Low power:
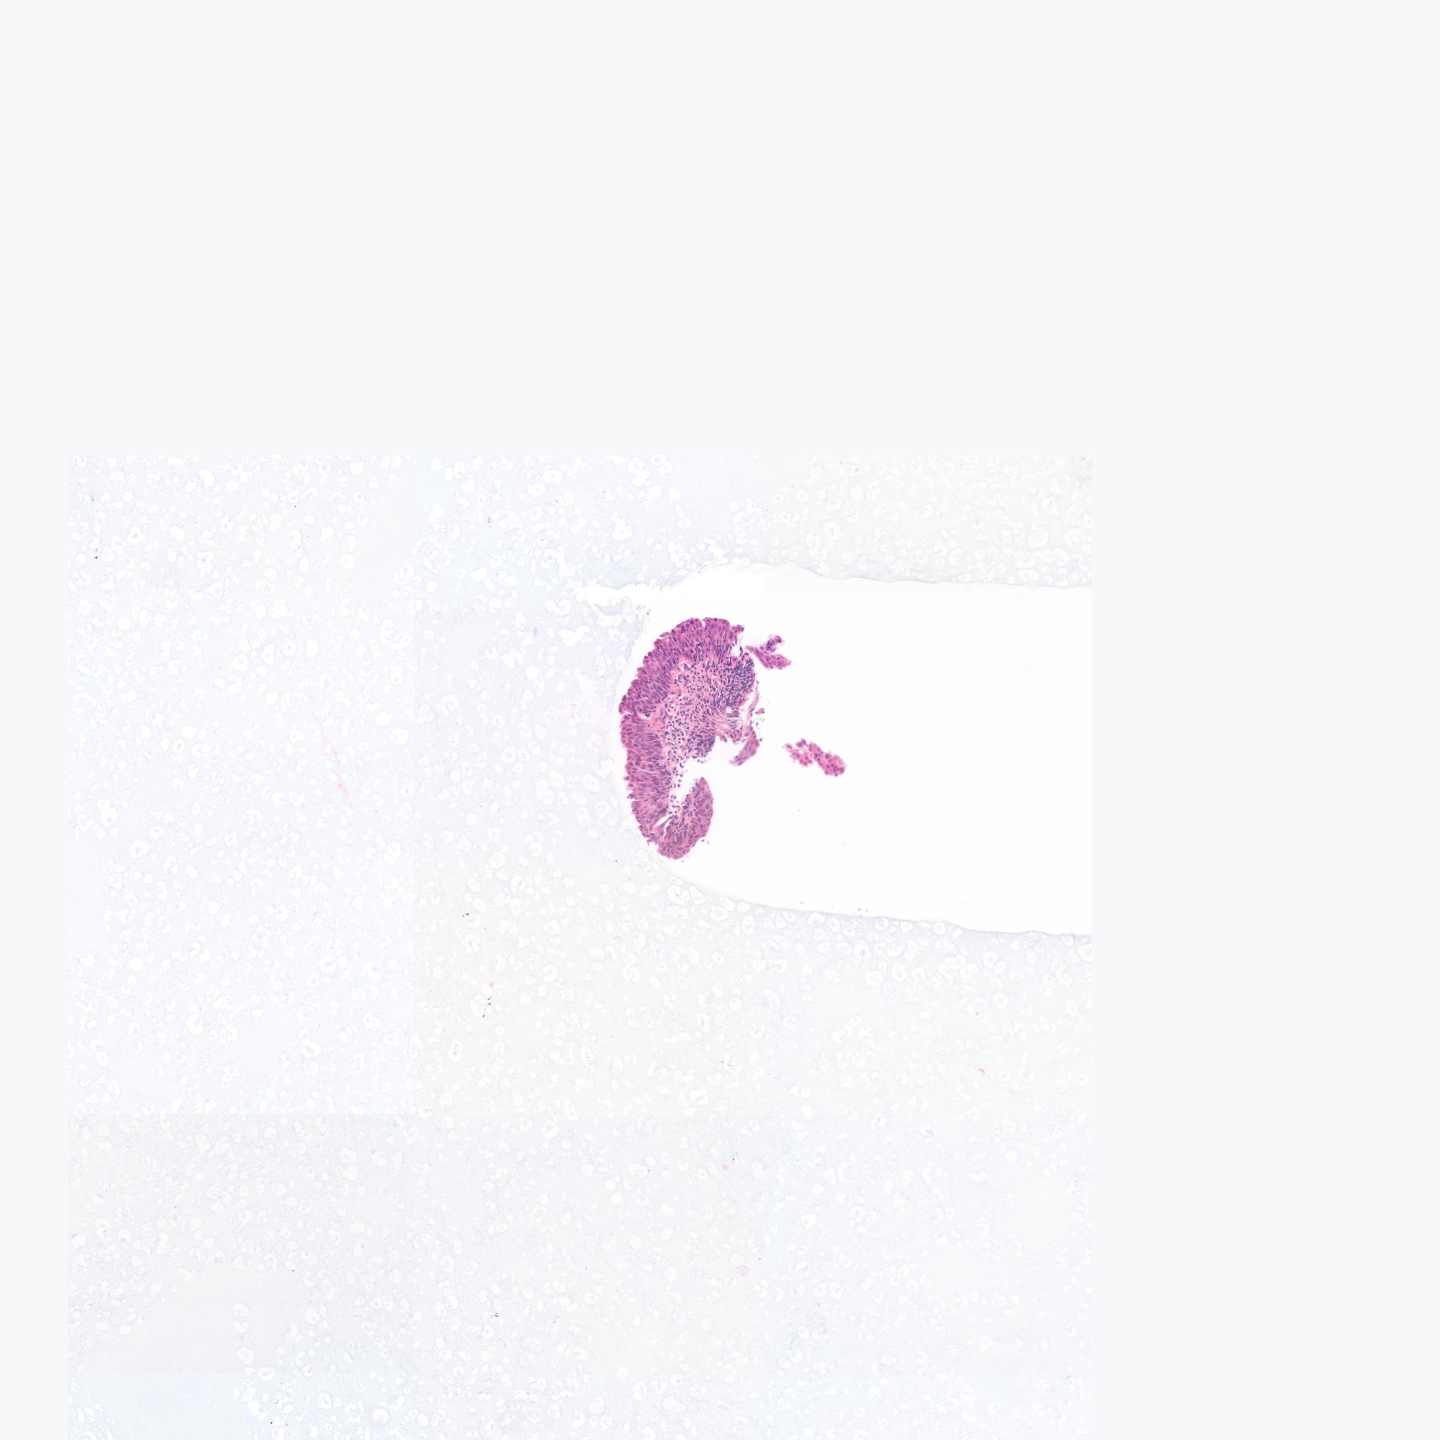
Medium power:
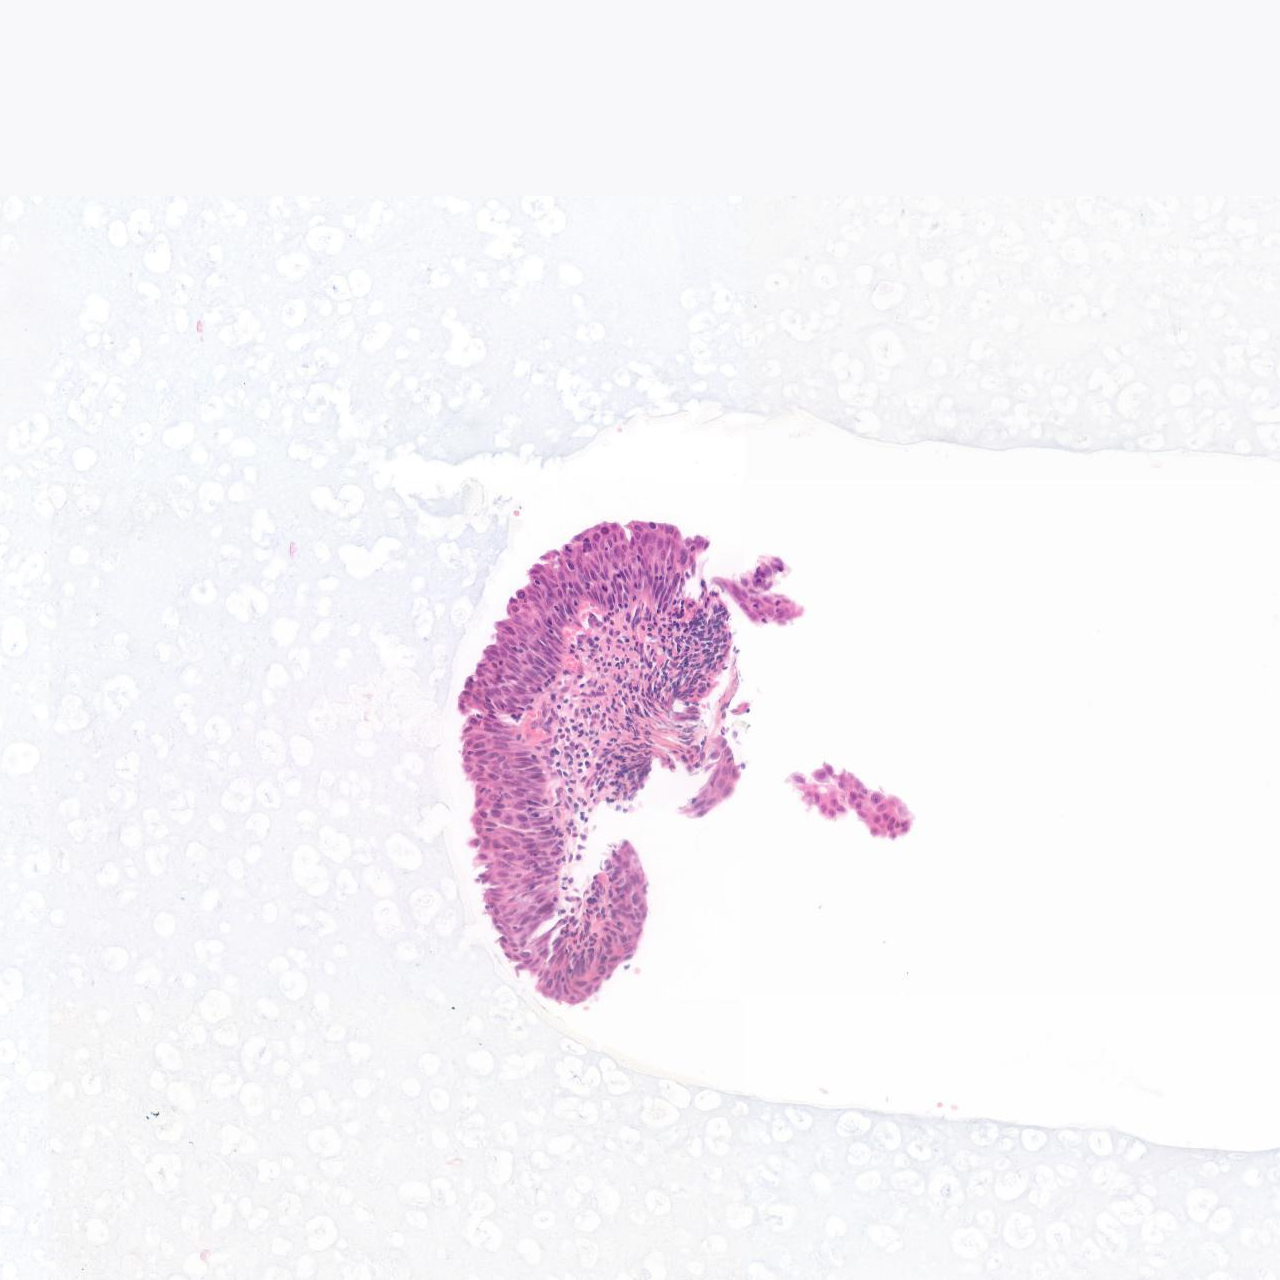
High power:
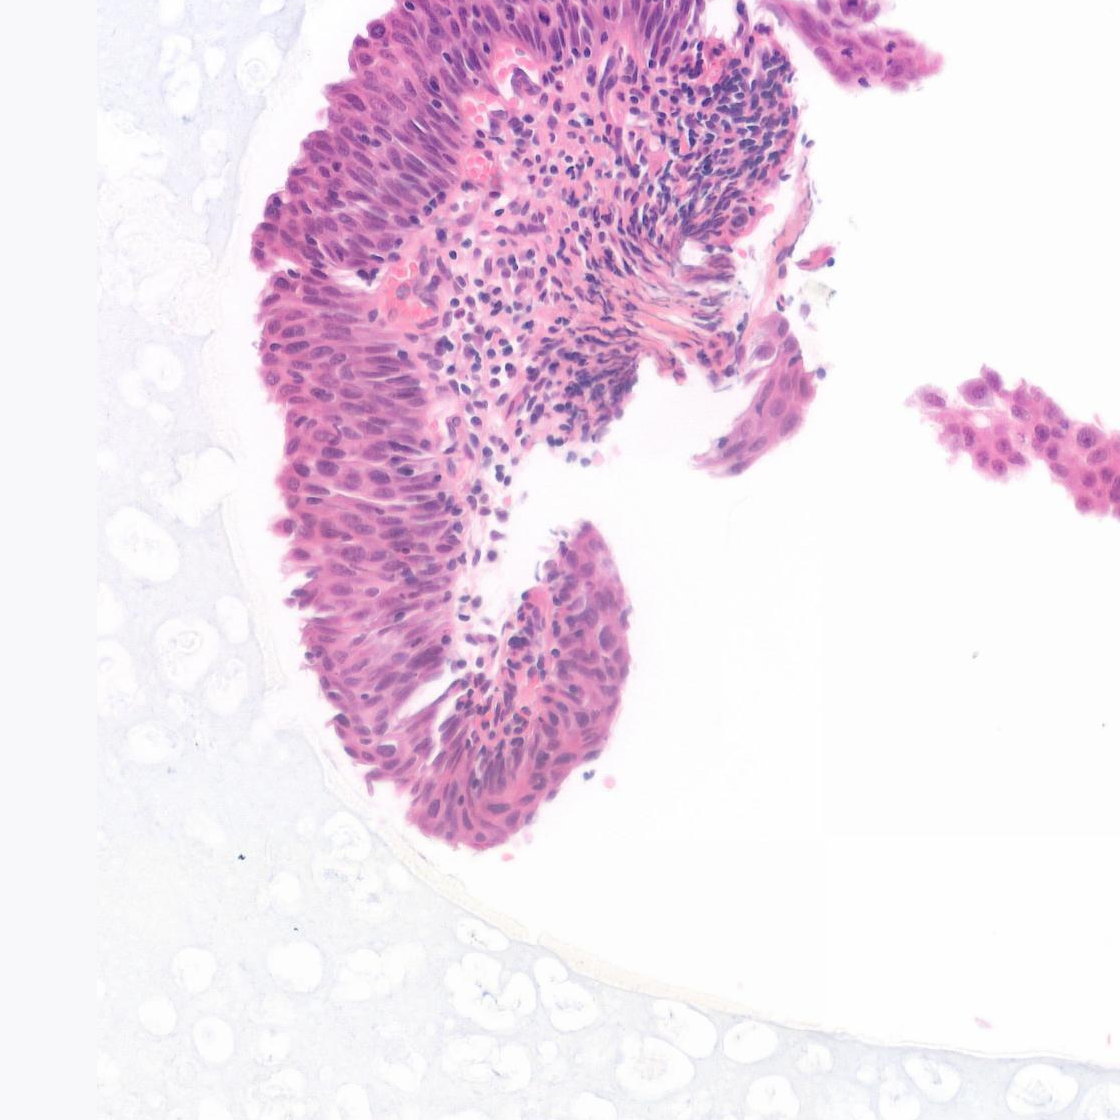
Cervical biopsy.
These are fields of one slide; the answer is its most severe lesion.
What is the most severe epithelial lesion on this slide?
HSIL (high-grade squamous intraepithelial lesion).